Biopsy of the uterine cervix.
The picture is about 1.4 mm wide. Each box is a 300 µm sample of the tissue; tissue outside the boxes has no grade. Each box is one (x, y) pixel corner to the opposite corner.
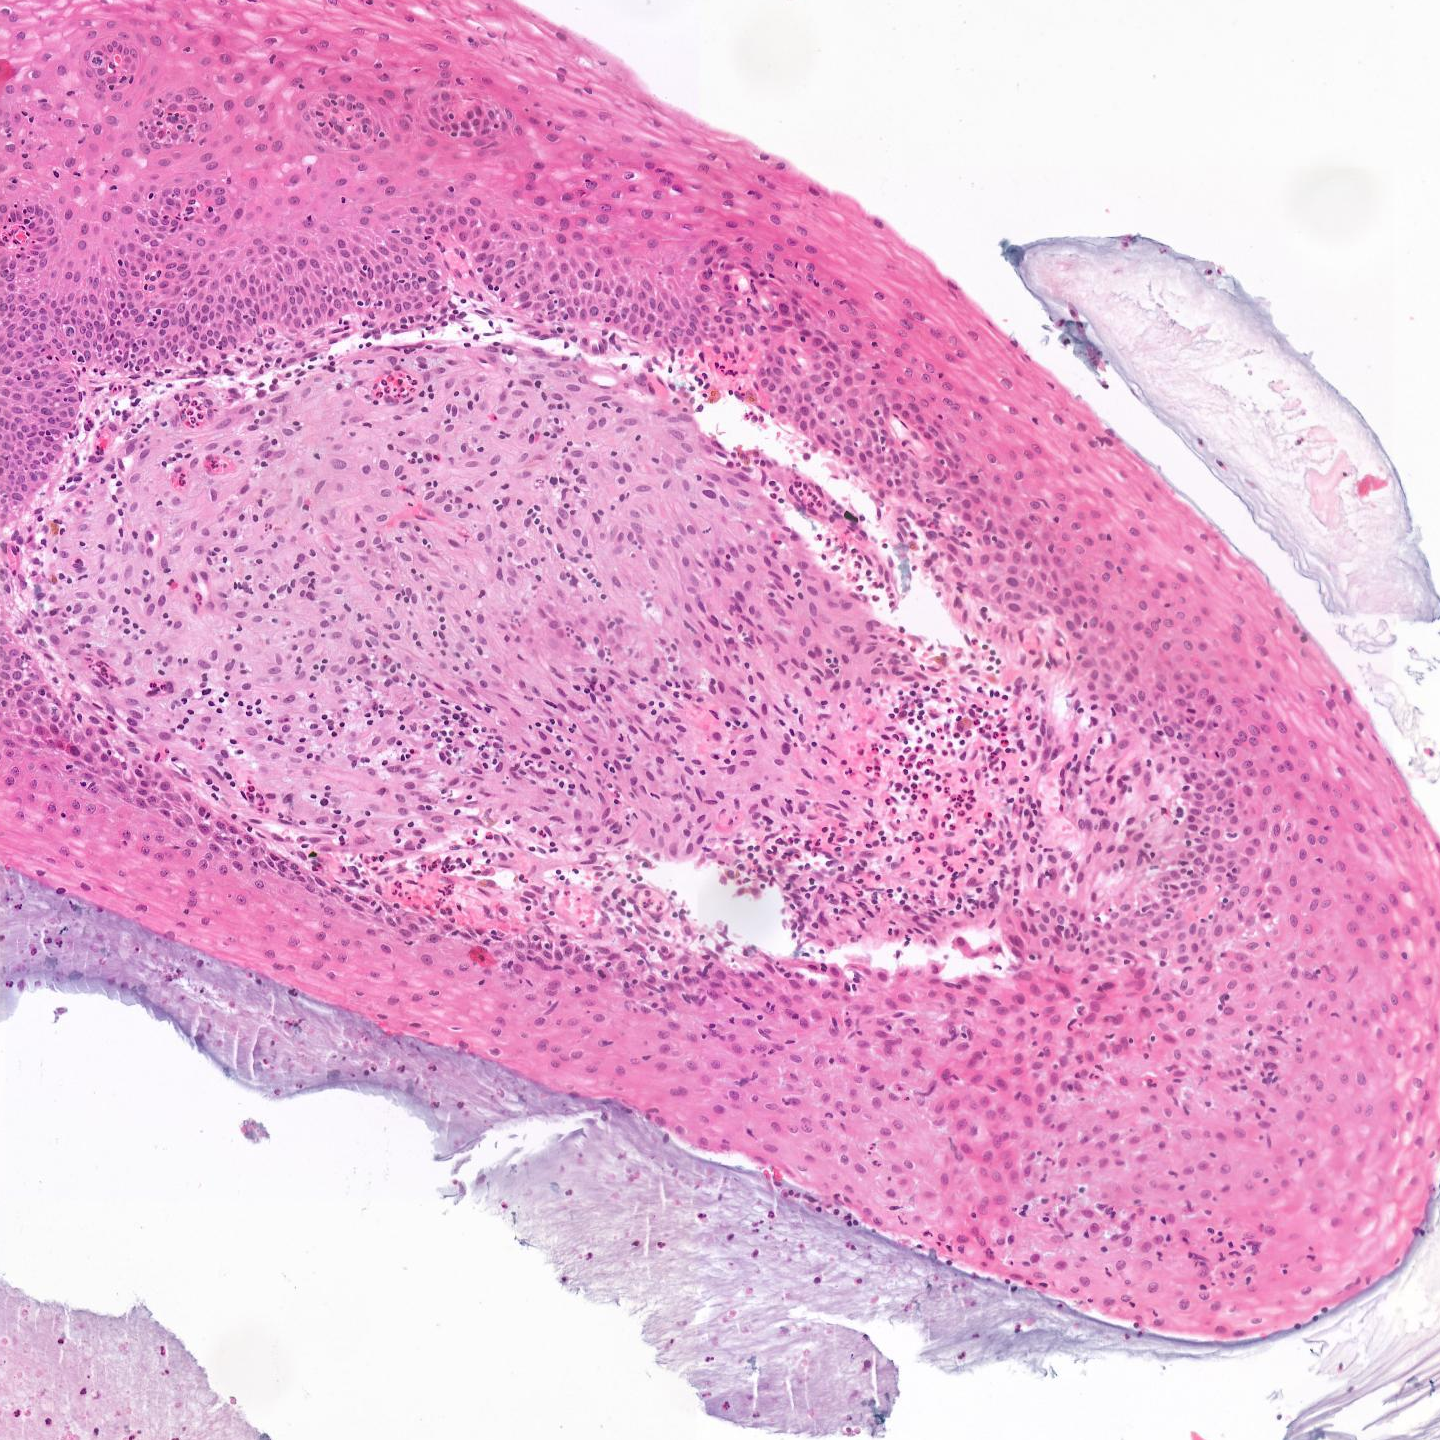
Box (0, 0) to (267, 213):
Benign (normal or subnormal).
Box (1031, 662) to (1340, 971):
Benign (normal or subnormal).
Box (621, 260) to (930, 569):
Benign (normal or subnormal).
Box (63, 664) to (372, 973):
Benign (normal or subnormal).
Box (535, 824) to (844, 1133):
Benign (normal or subnormal).